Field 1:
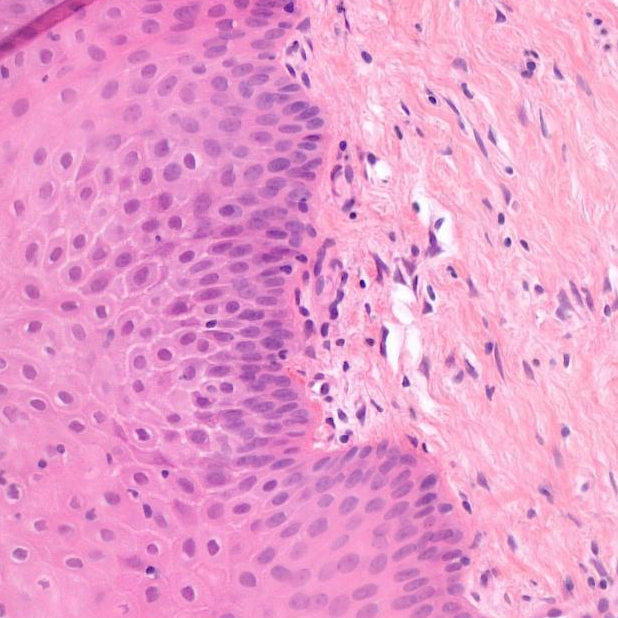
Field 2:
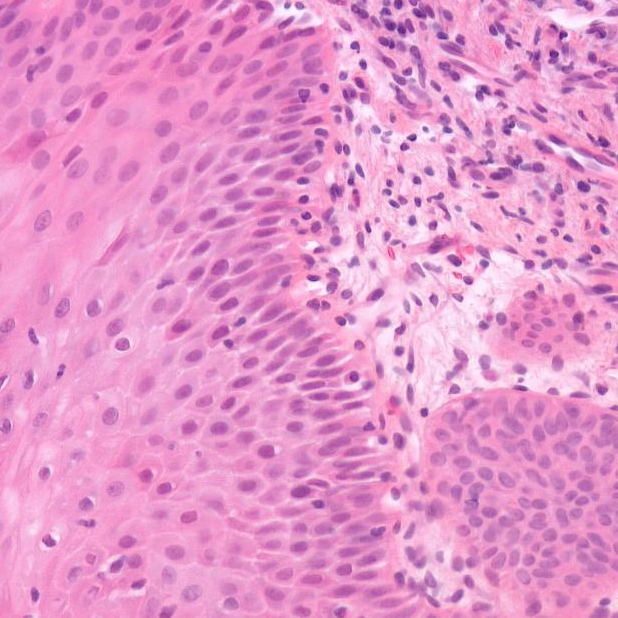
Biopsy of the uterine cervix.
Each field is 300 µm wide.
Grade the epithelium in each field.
Field 1: benign (normal or subnormal).
Field 2: benign (normal or subnormal).